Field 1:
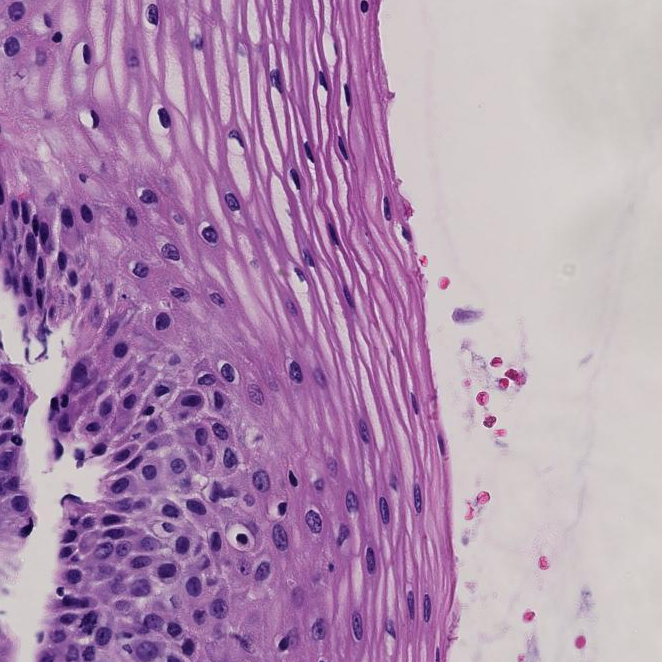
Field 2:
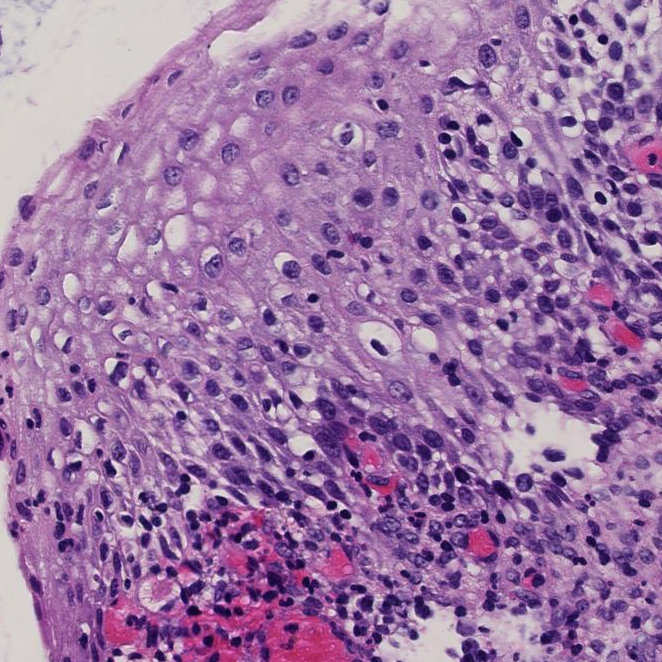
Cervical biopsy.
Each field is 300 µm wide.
Field 1: benign (normal or subnormal).
Field 2: LSIL (low-grade squamous intraepithelial lesion).